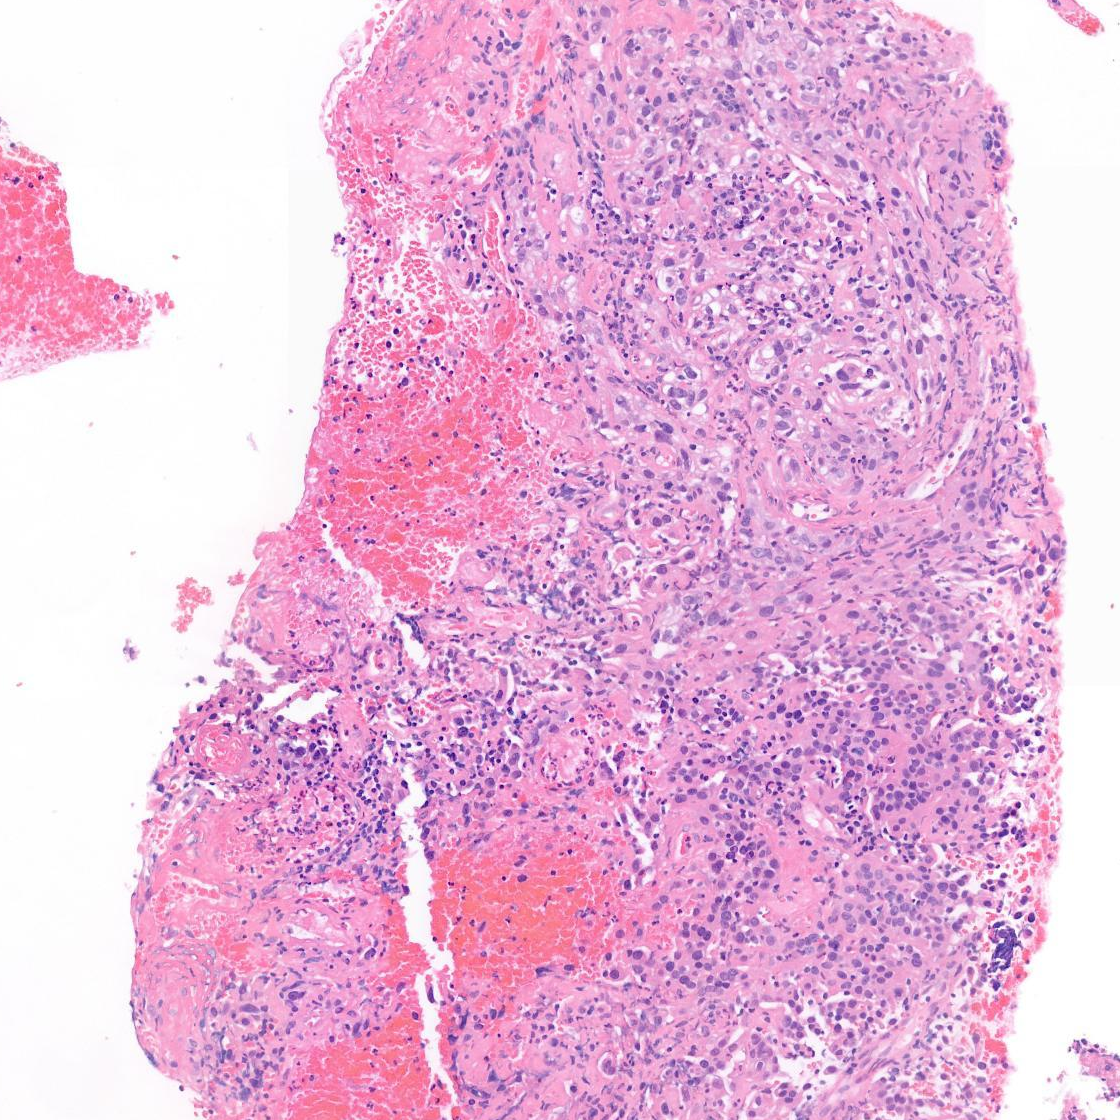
Cervical biopsy.
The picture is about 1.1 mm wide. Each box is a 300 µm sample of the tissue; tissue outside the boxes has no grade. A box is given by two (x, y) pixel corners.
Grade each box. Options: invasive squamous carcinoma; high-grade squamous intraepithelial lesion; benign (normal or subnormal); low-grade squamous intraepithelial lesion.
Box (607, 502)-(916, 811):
Invasive squamous carcinoma.
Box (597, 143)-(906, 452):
Invasive squamous carcinoma.